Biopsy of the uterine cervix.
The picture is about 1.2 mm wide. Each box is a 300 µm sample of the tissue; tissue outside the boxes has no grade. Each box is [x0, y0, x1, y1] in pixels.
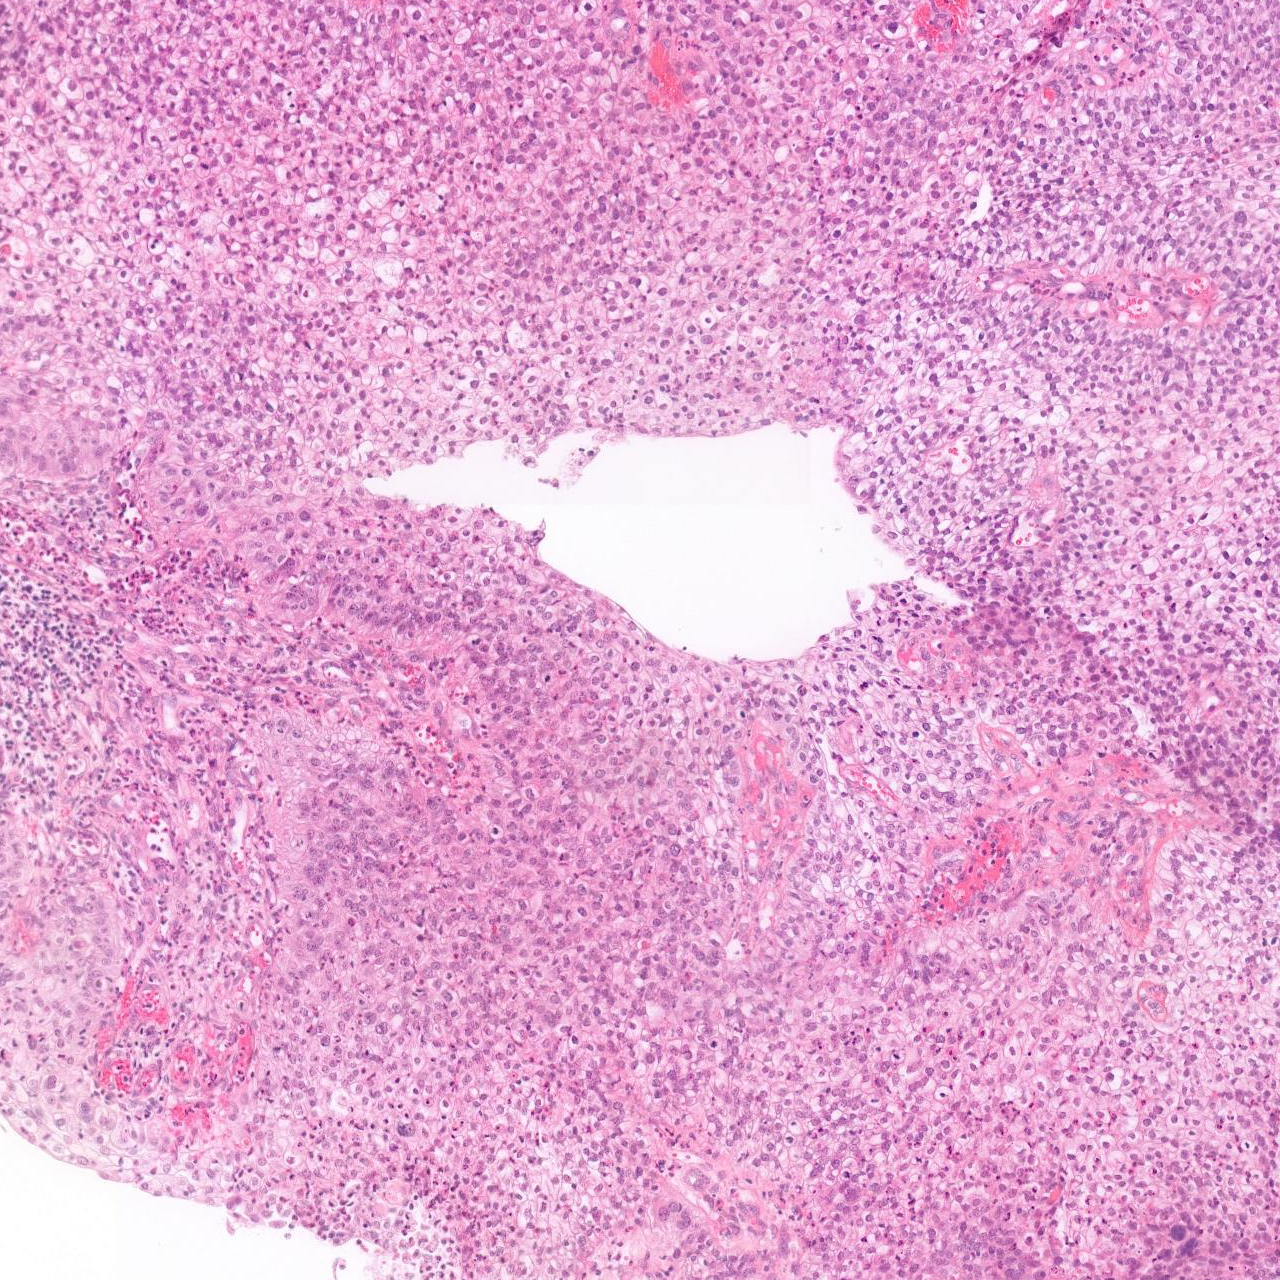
Invasive squamous carcinoma: [745, 775, 1055, 1084]